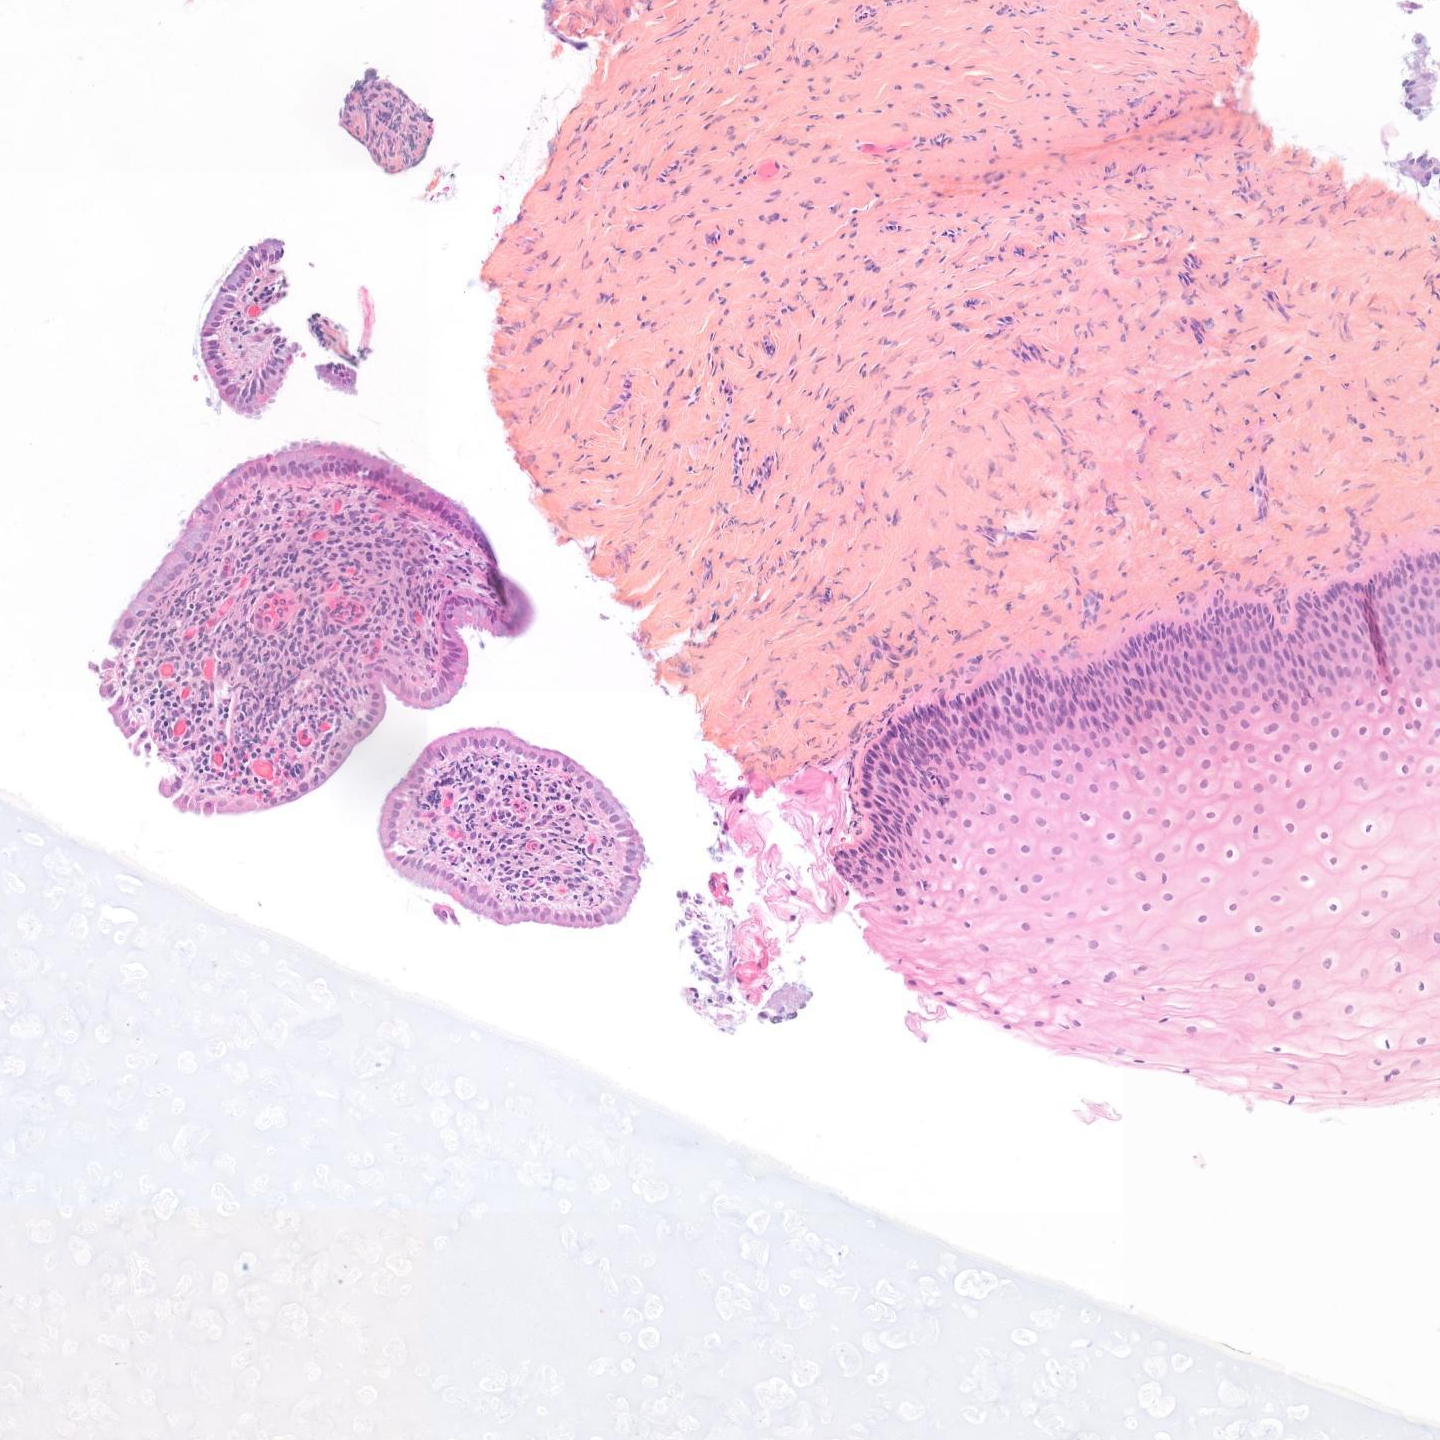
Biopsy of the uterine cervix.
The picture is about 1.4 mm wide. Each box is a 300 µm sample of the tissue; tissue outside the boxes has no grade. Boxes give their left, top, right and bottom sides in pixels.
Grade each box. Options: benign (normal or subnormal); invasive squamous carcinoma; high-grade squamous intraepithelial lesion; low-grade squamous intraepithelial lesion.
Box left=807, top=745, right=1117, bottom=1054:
Benign (normal or subnormal).
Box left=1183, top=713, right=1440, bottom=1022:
Benign (normal or subnormal).